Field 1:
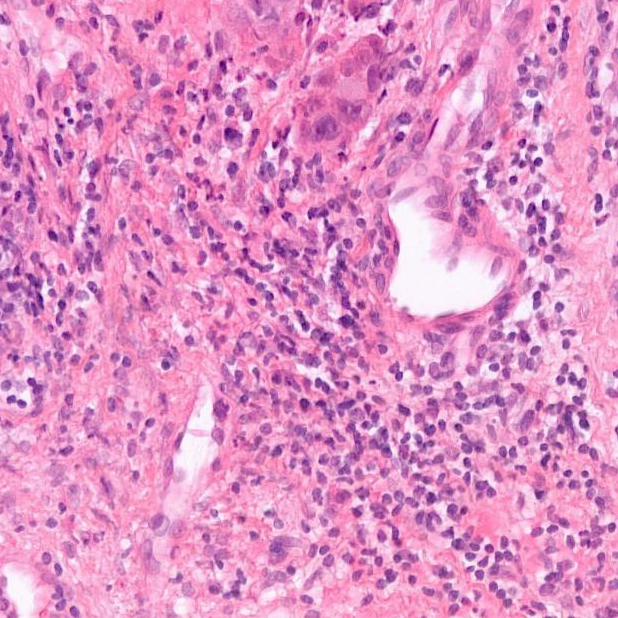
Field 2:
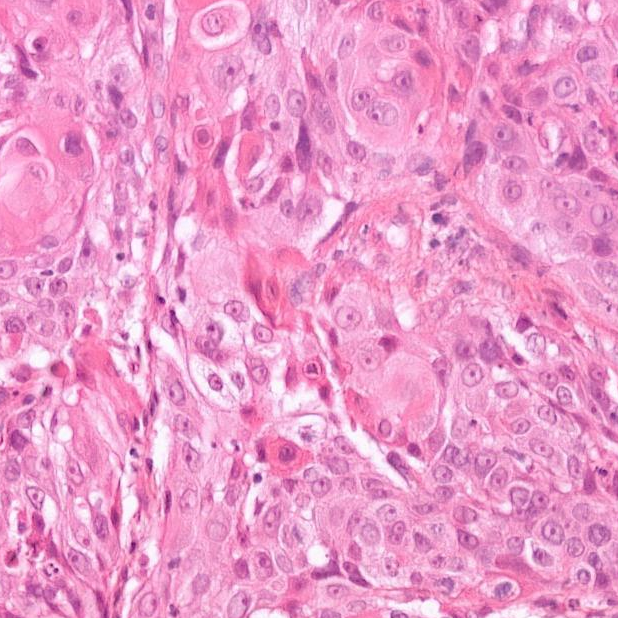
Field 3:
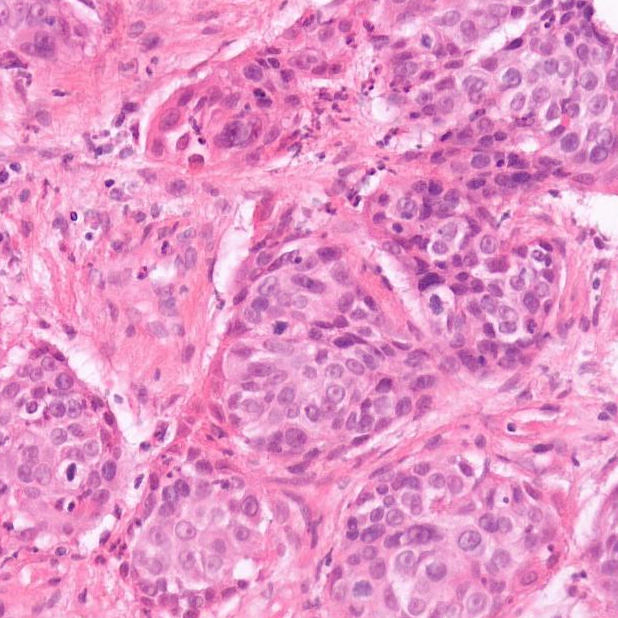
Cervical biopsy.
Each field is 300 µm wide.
Field 1: invasive squamous carcinoma.
Field 2: invasive squamous carcinoma.
Field 3: invasive squamous carcinoma.